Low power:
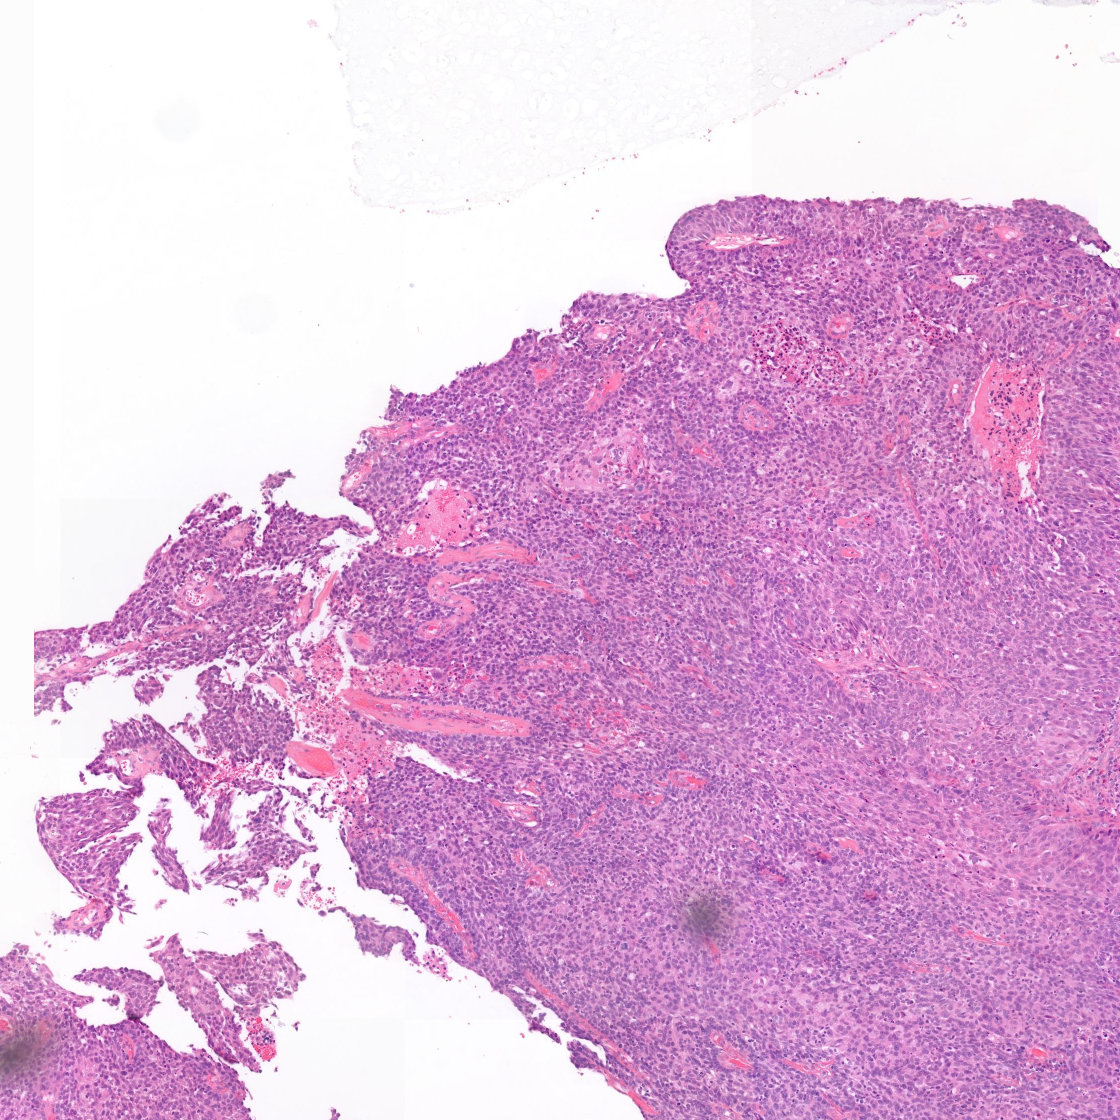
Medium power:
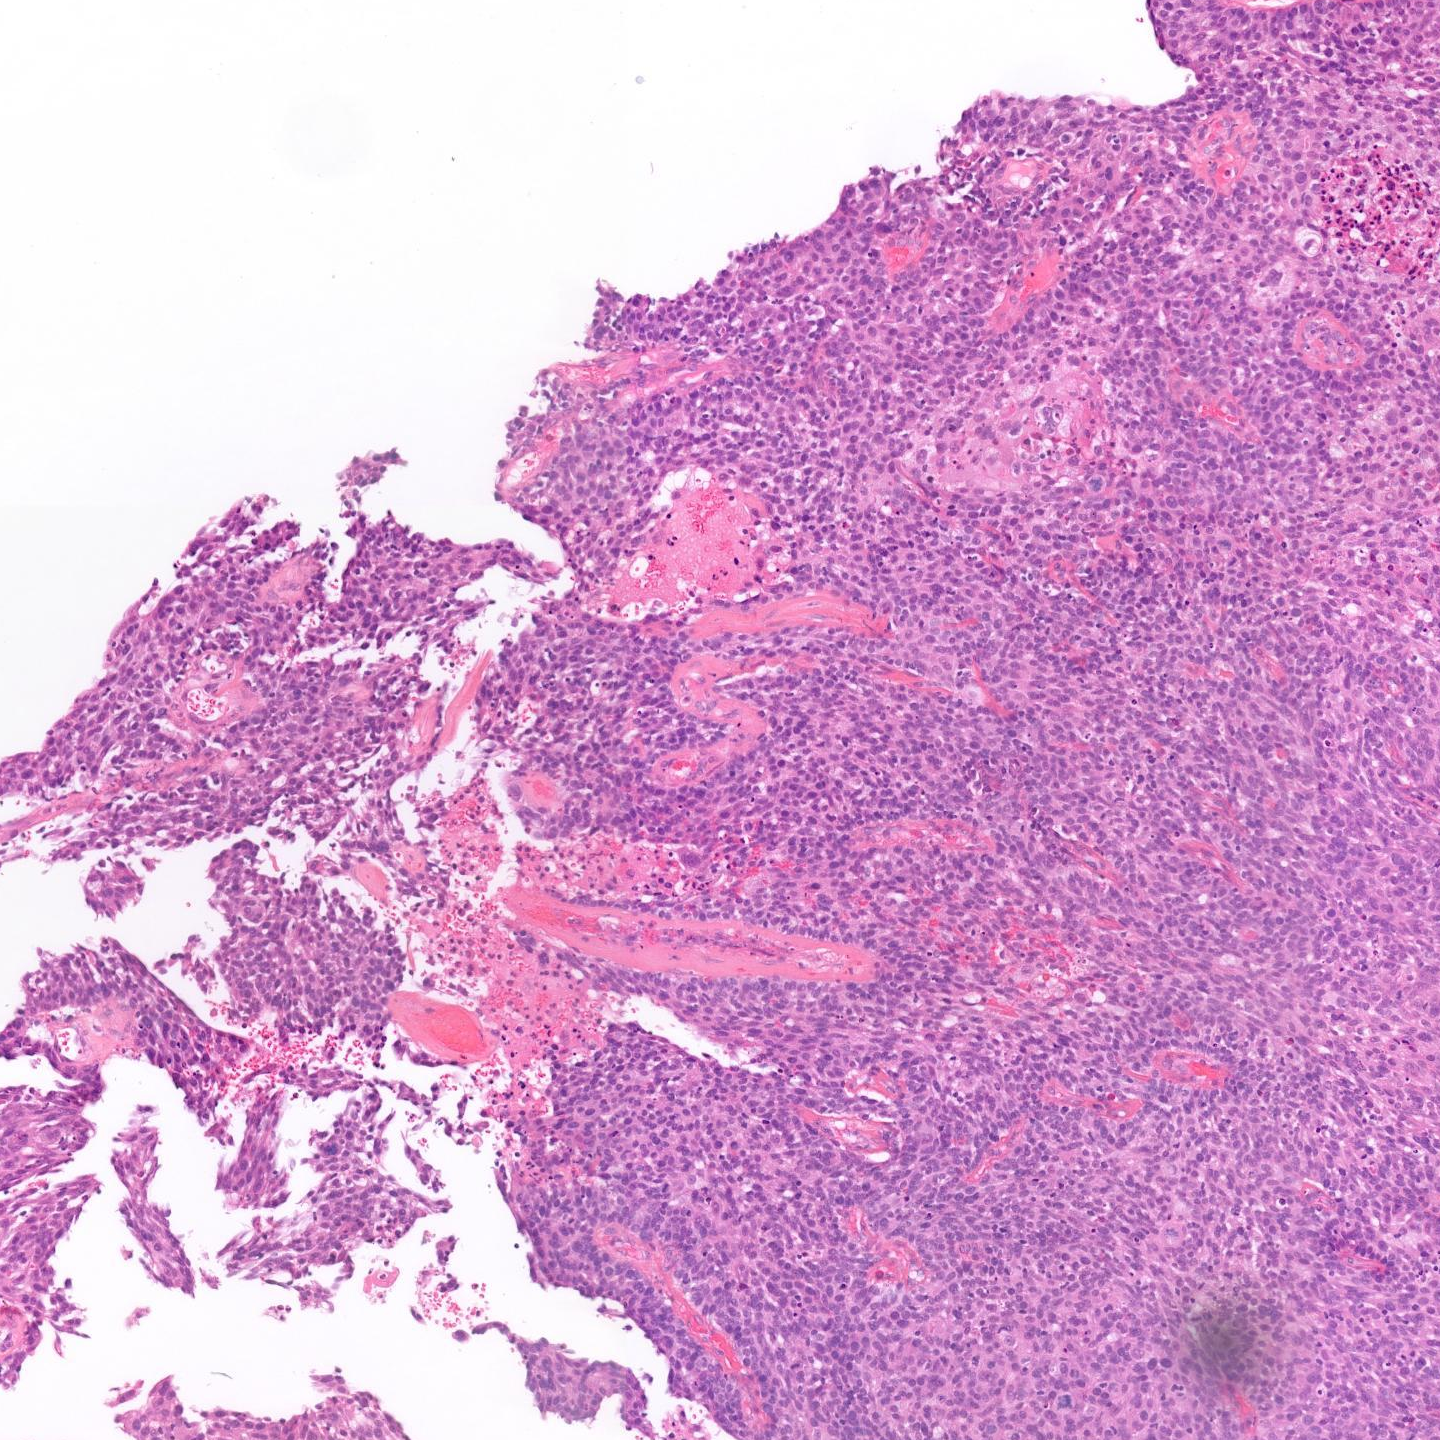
Cervical biopsy.
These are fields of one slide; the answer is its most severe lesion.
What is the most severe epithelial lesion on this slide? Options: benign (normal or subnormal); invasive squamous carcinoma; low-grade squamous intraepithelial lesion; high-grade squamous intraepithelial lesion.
Invasive squamous carcinoma.